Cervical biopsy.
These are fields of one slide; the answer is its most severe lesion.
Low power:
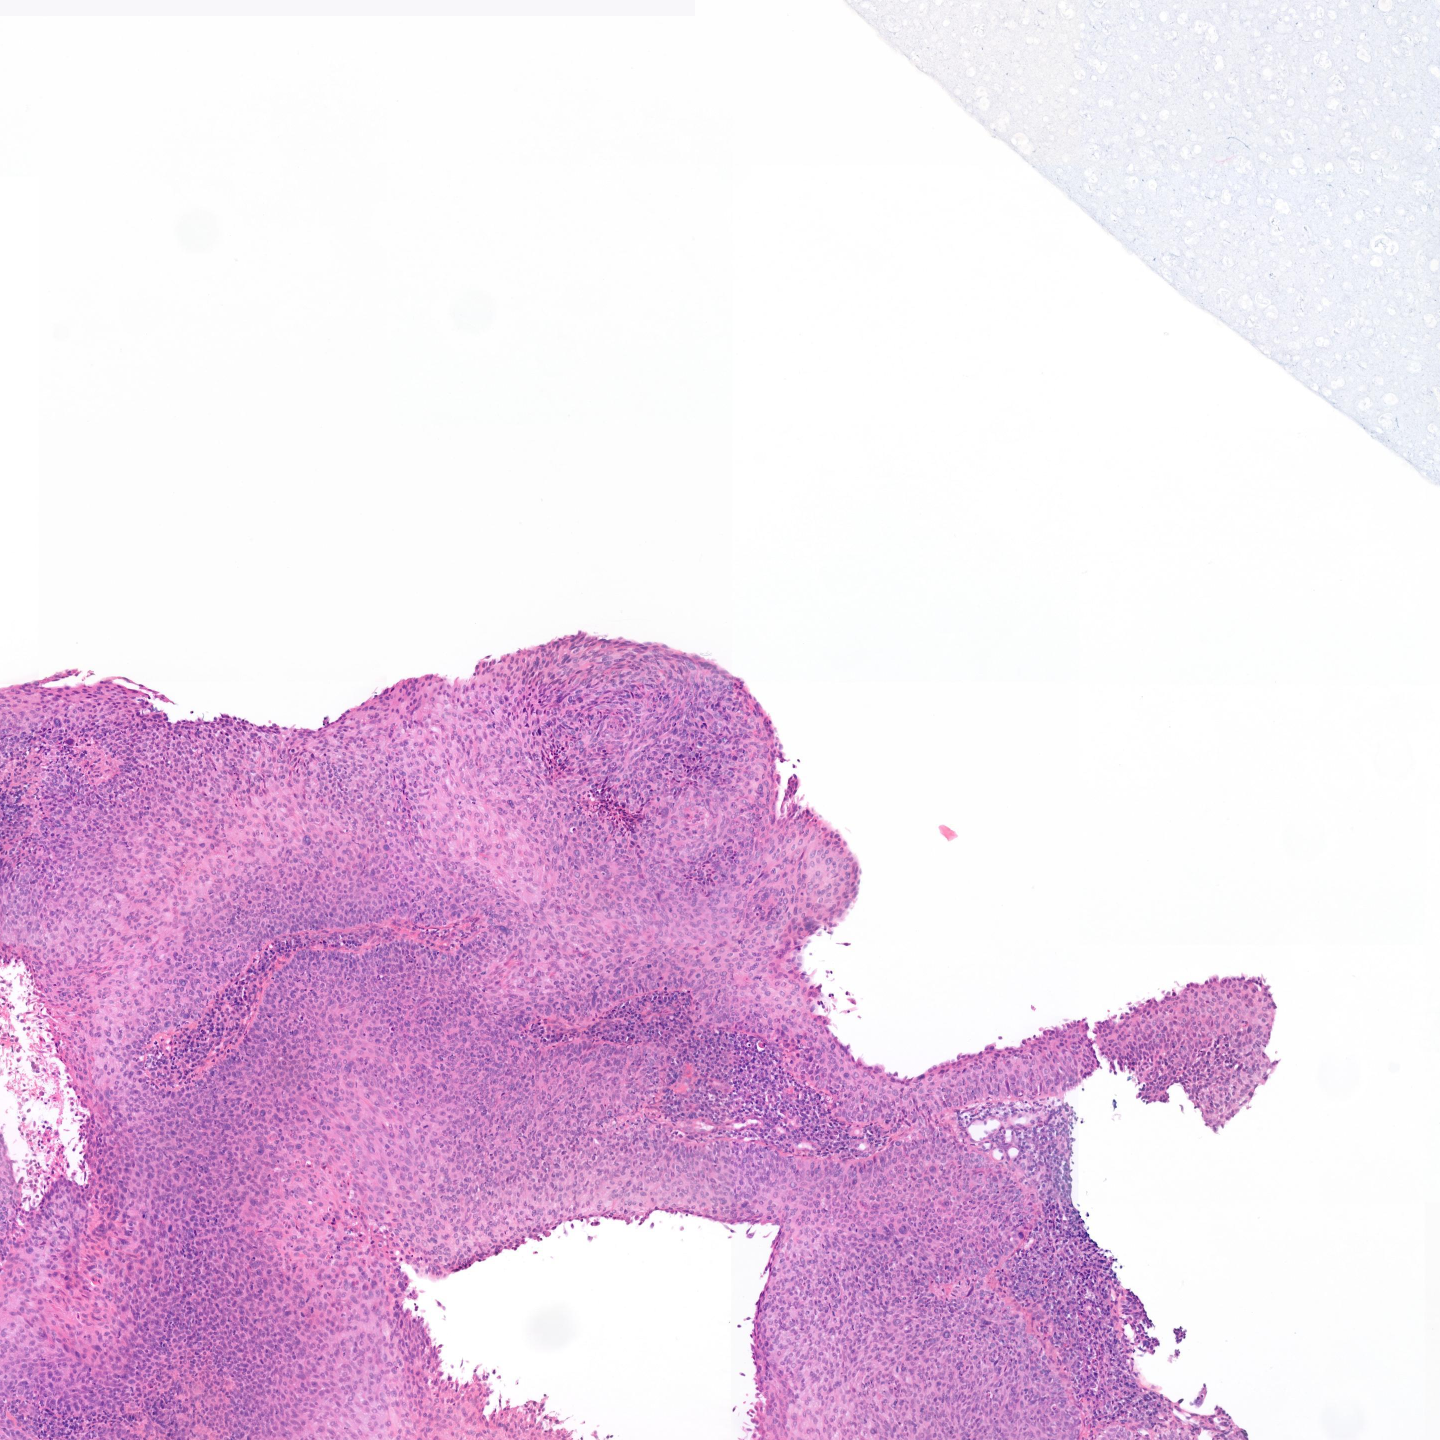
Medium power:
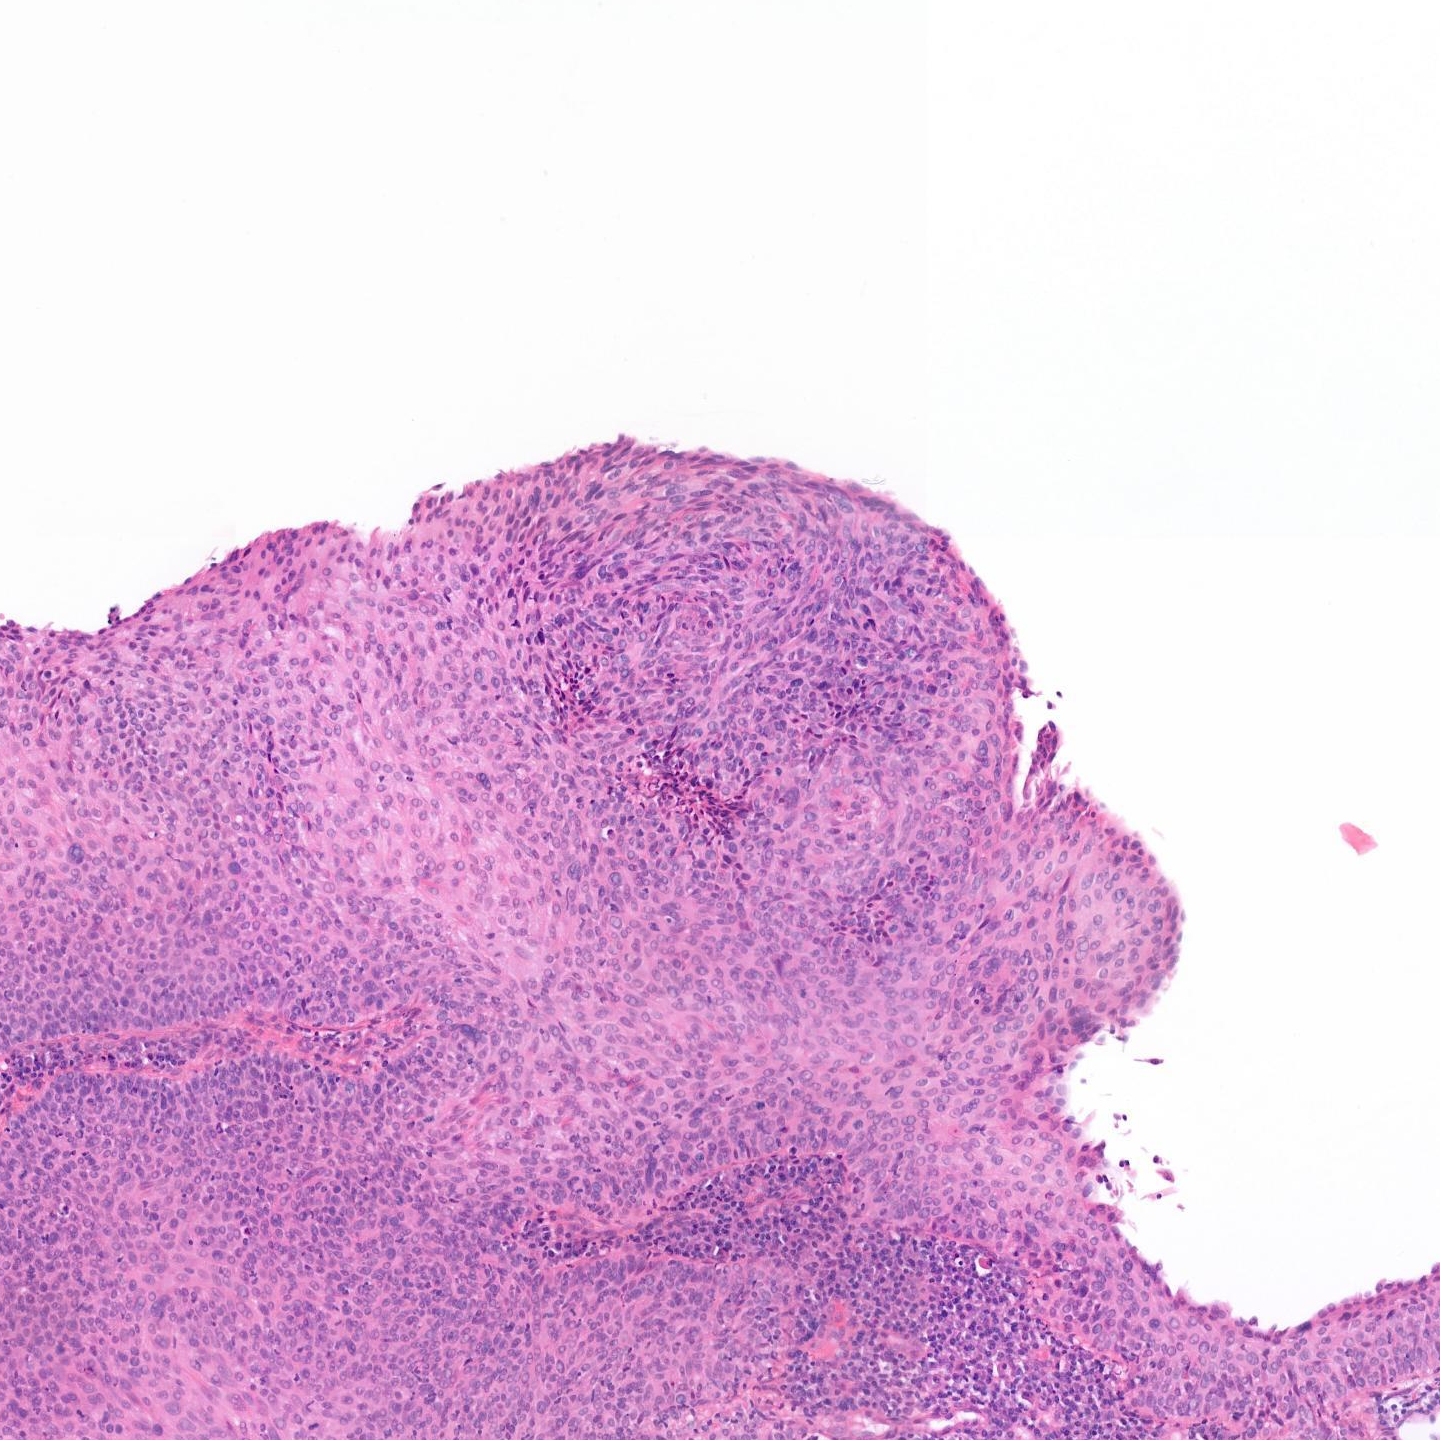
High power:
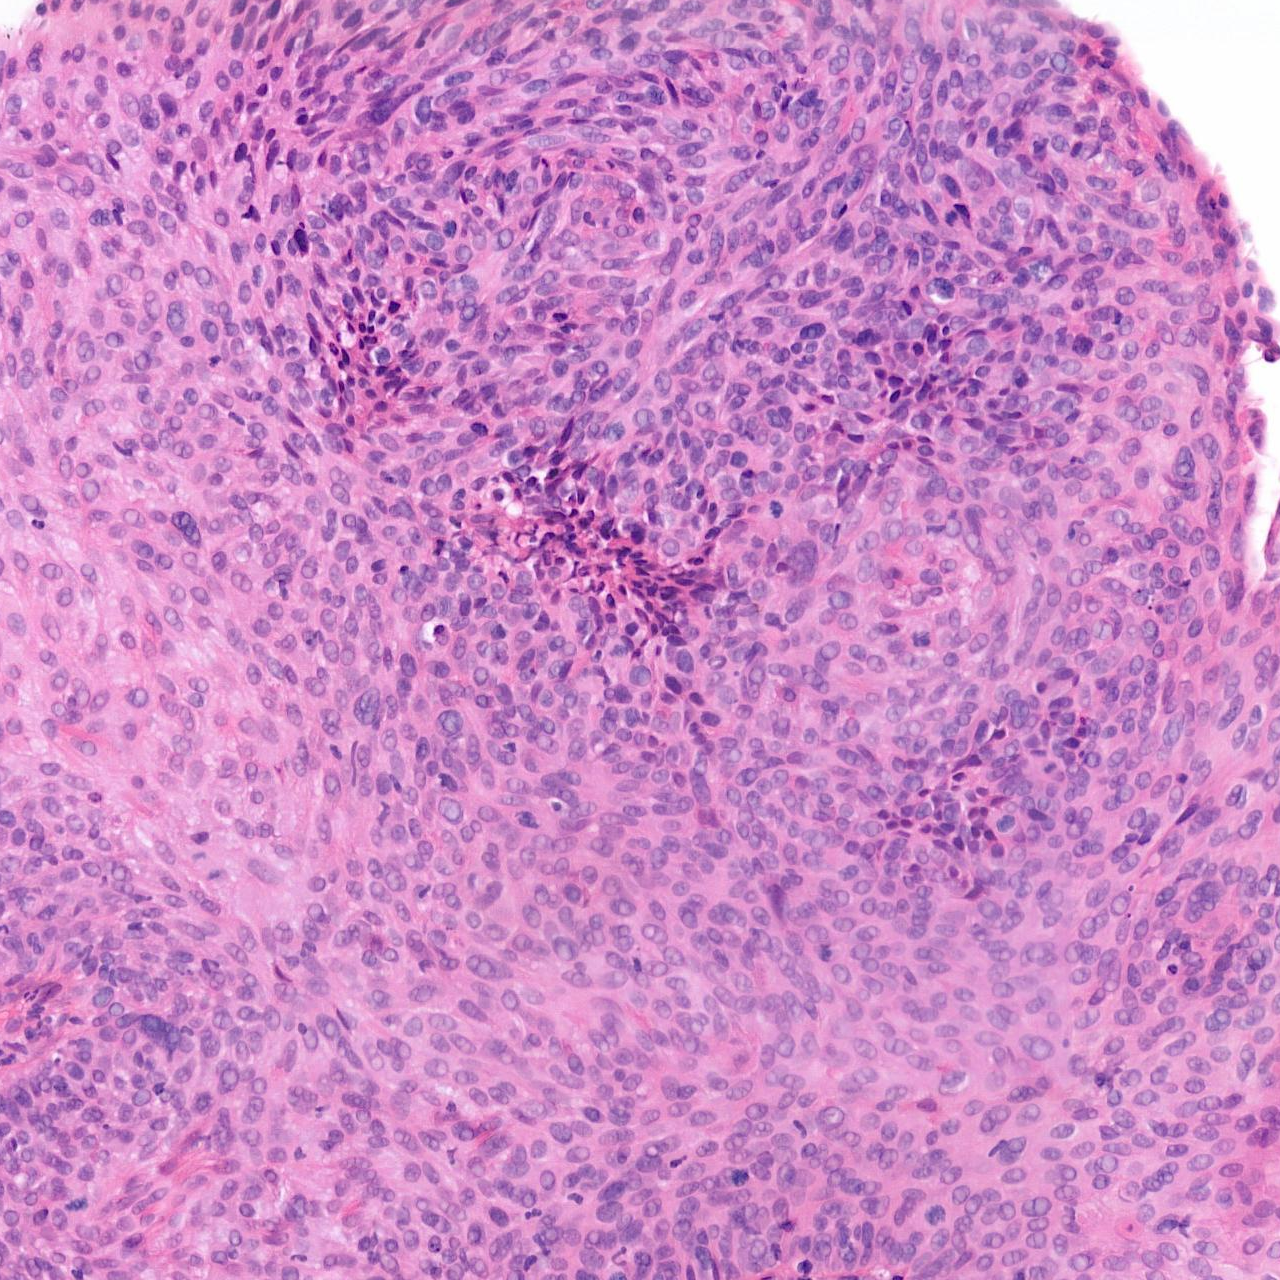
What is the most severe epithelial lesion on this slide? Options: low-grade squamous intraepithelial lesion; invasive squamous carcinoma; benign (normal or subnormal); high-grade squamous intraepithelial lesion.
Invasive squamous carcinoma.